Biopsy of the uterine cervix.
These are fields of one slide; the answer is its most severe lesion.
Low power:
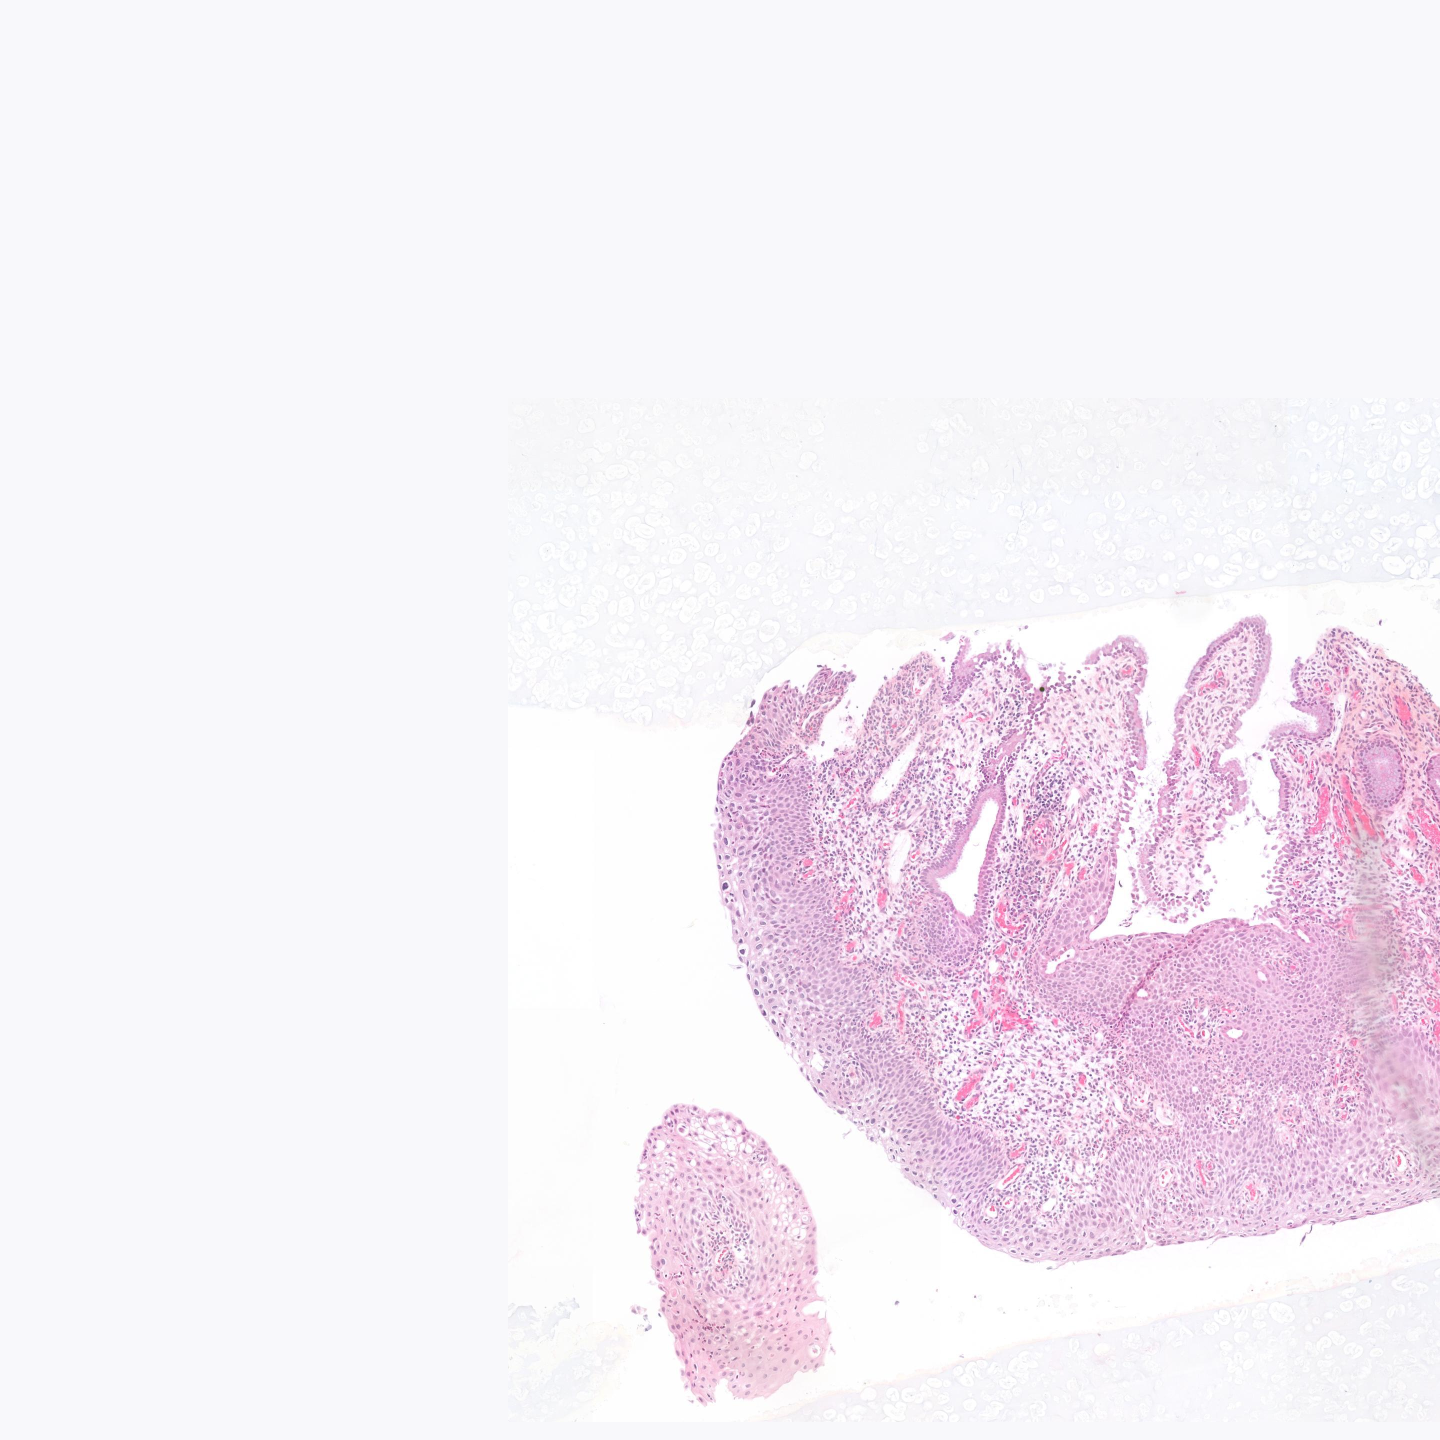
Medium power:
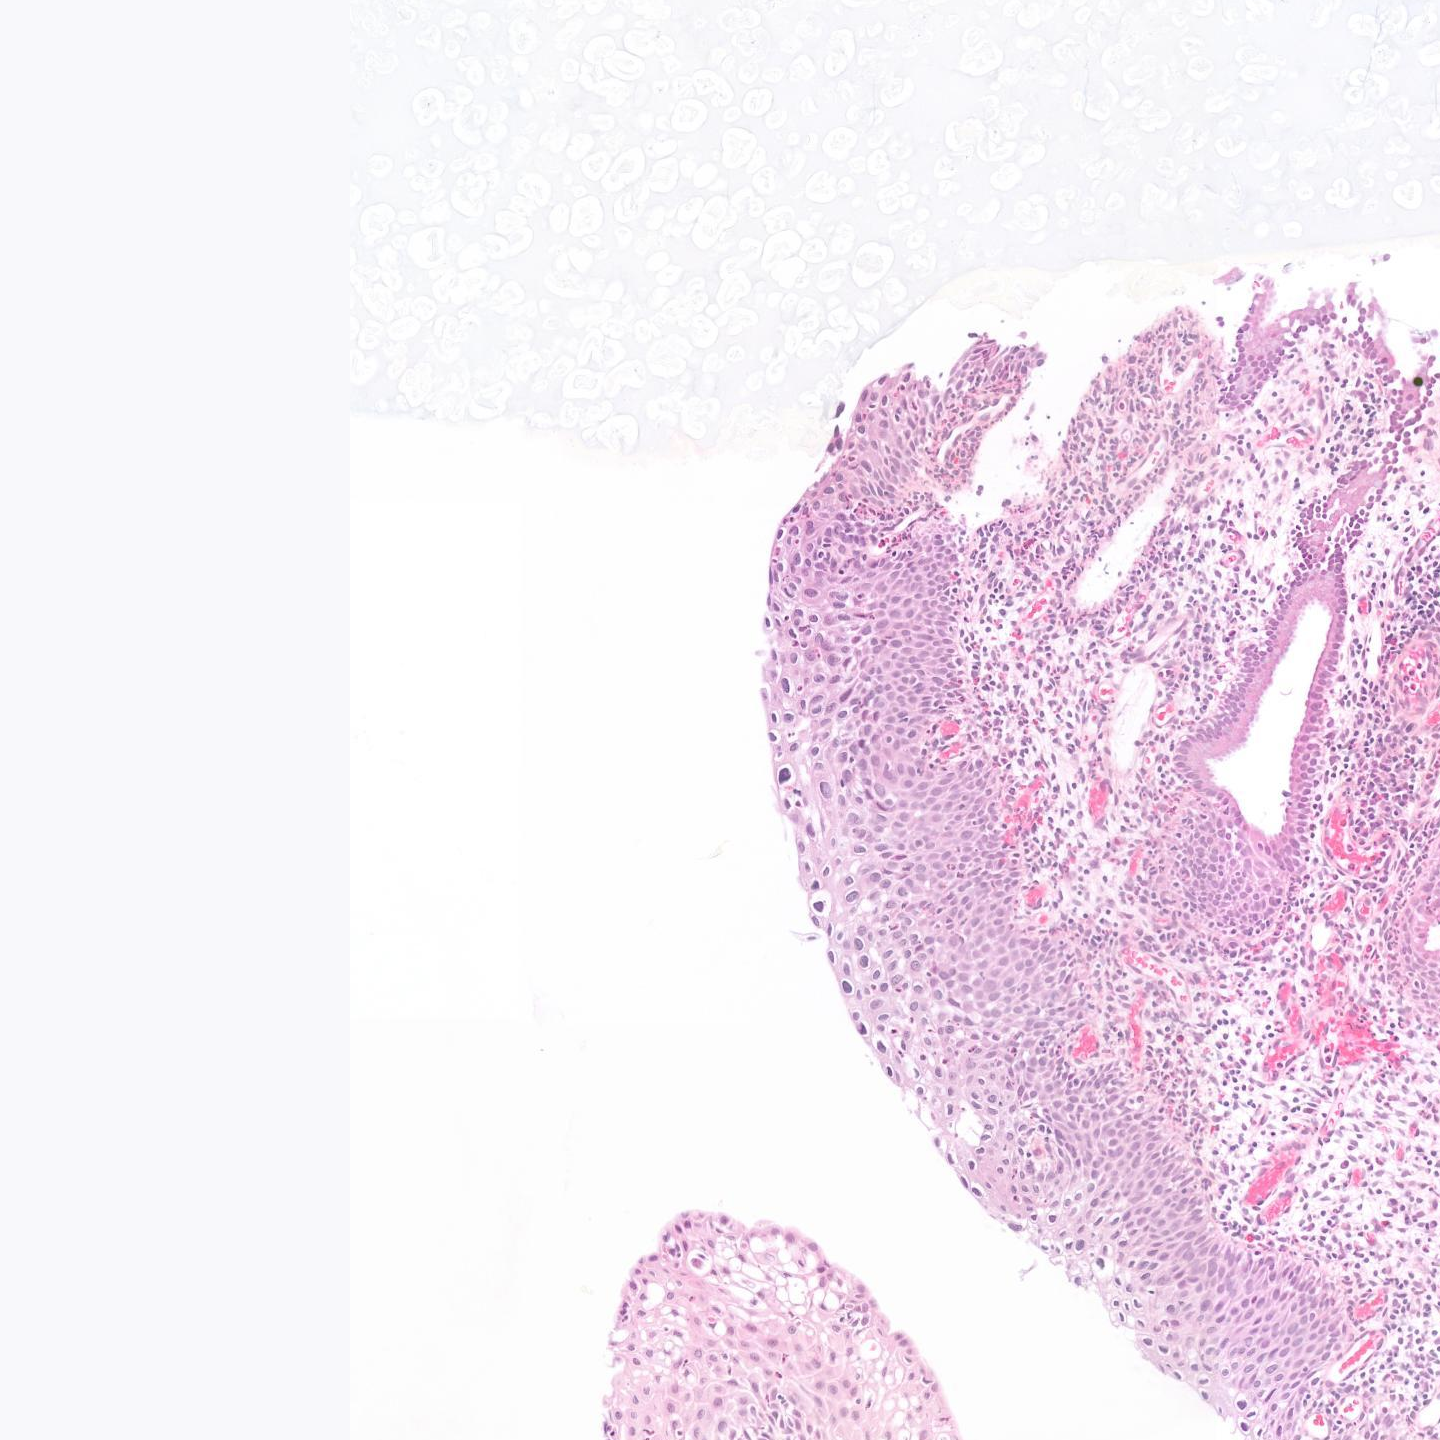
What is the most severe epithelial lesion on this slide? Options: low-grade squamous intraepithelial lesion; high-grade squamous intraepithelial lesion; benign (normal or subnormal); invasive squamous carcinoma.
High-grade squamous intraepithelial lesion.